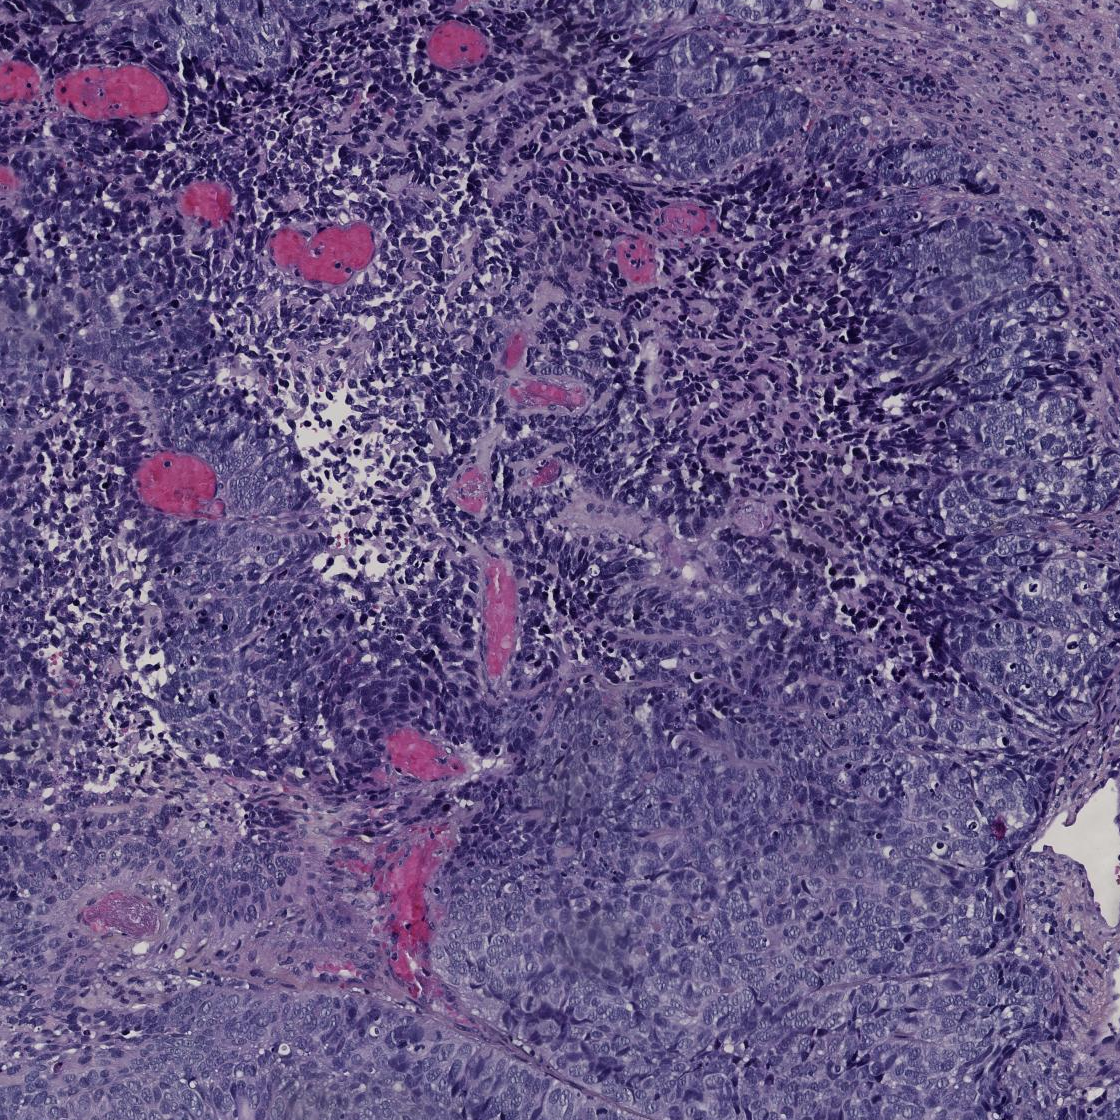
Cervical biopsy.
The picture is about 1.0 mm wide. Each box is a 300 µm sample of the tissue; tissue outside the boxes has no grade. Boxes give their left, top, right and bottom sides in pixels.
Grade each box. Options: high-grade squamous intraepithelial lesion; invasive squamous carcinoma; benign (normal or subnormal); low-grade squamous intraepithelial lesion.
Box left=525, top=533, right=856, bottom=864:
Invasive squamous carcinoma.